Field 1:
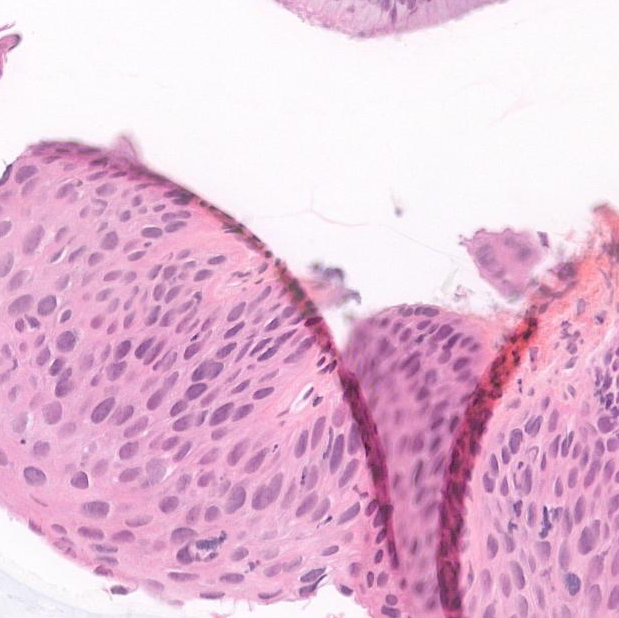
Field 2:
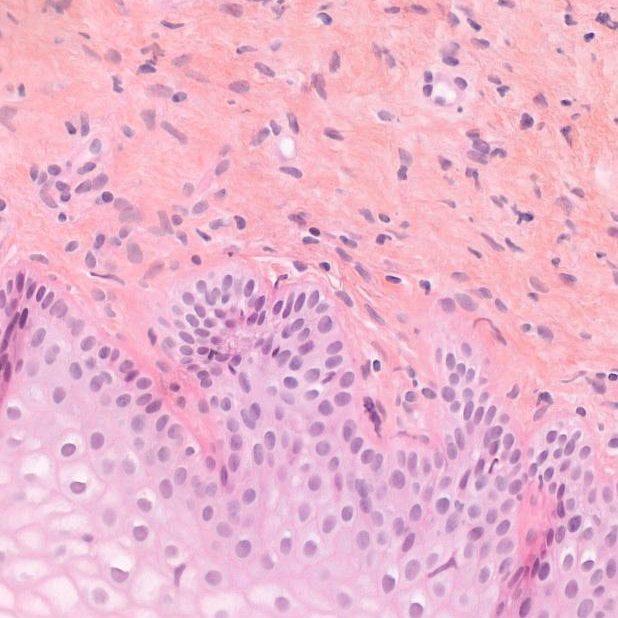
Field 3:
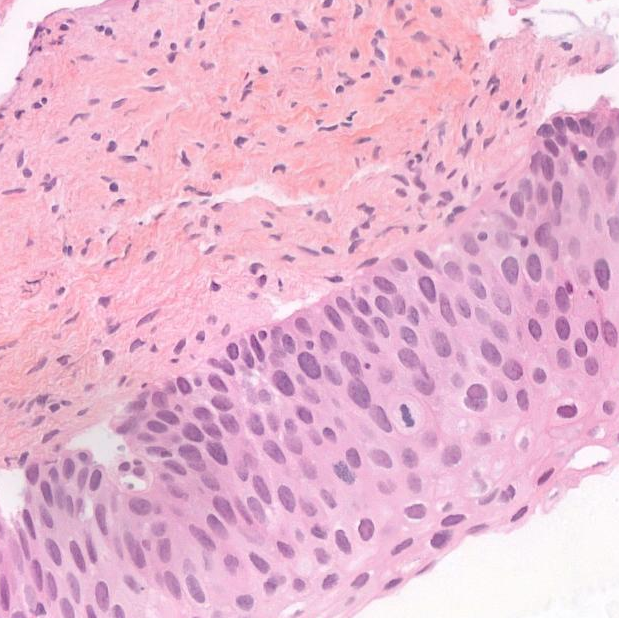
Cervical biopsy.
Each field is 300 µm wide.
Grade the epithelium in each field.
Field 1: high-grade squamous intraepithelial lesion.
Field 2: benign.
Field 3: high-grade squamous intraepithelial lesion.